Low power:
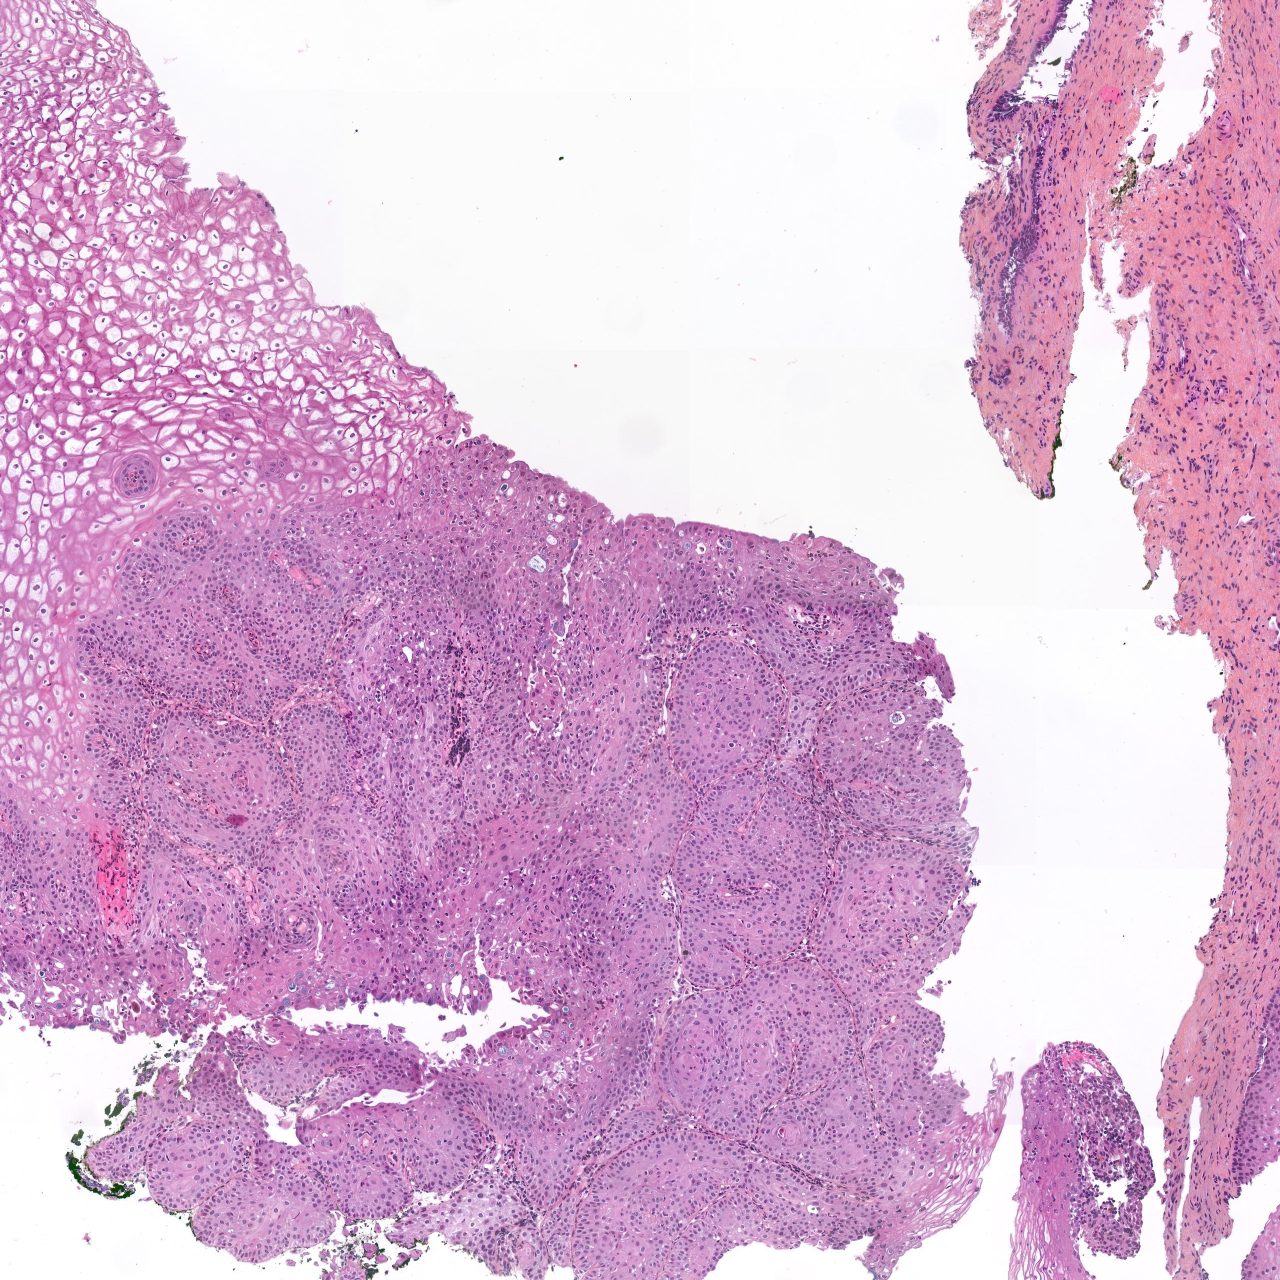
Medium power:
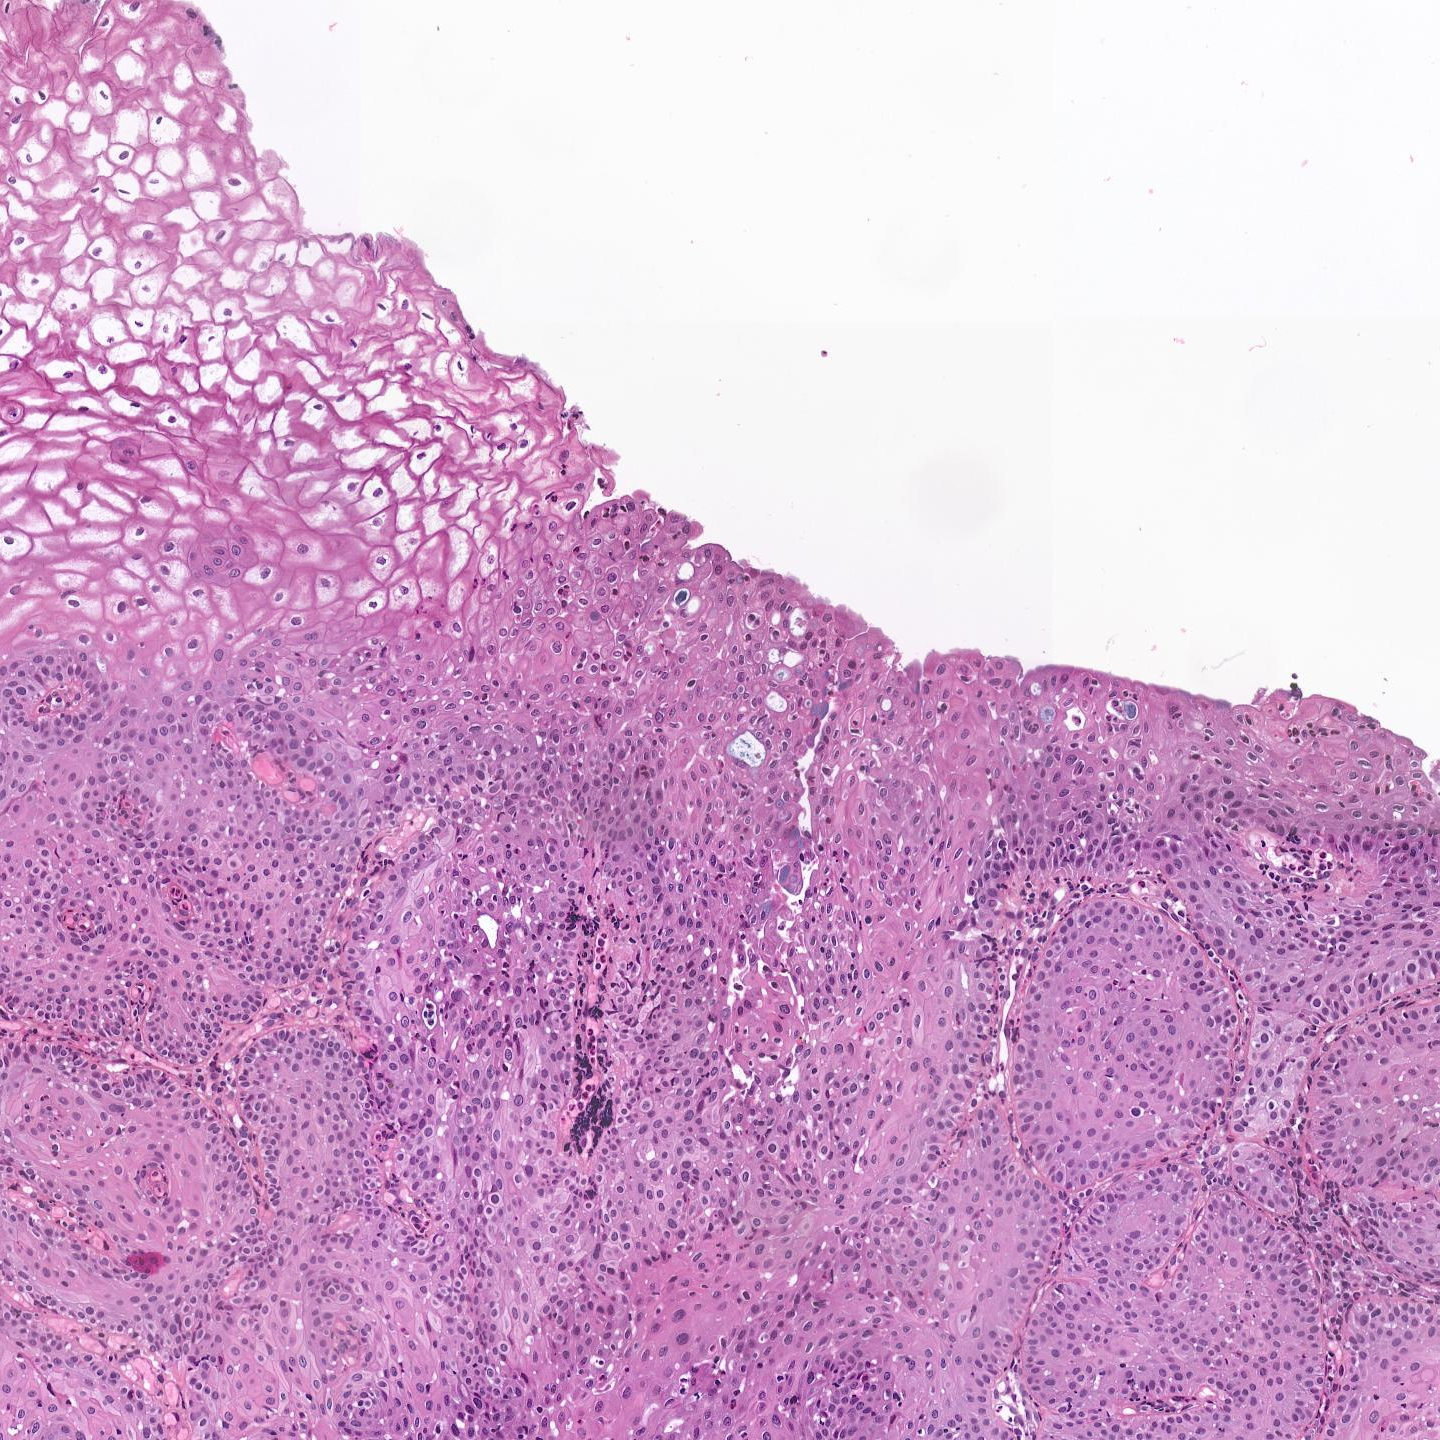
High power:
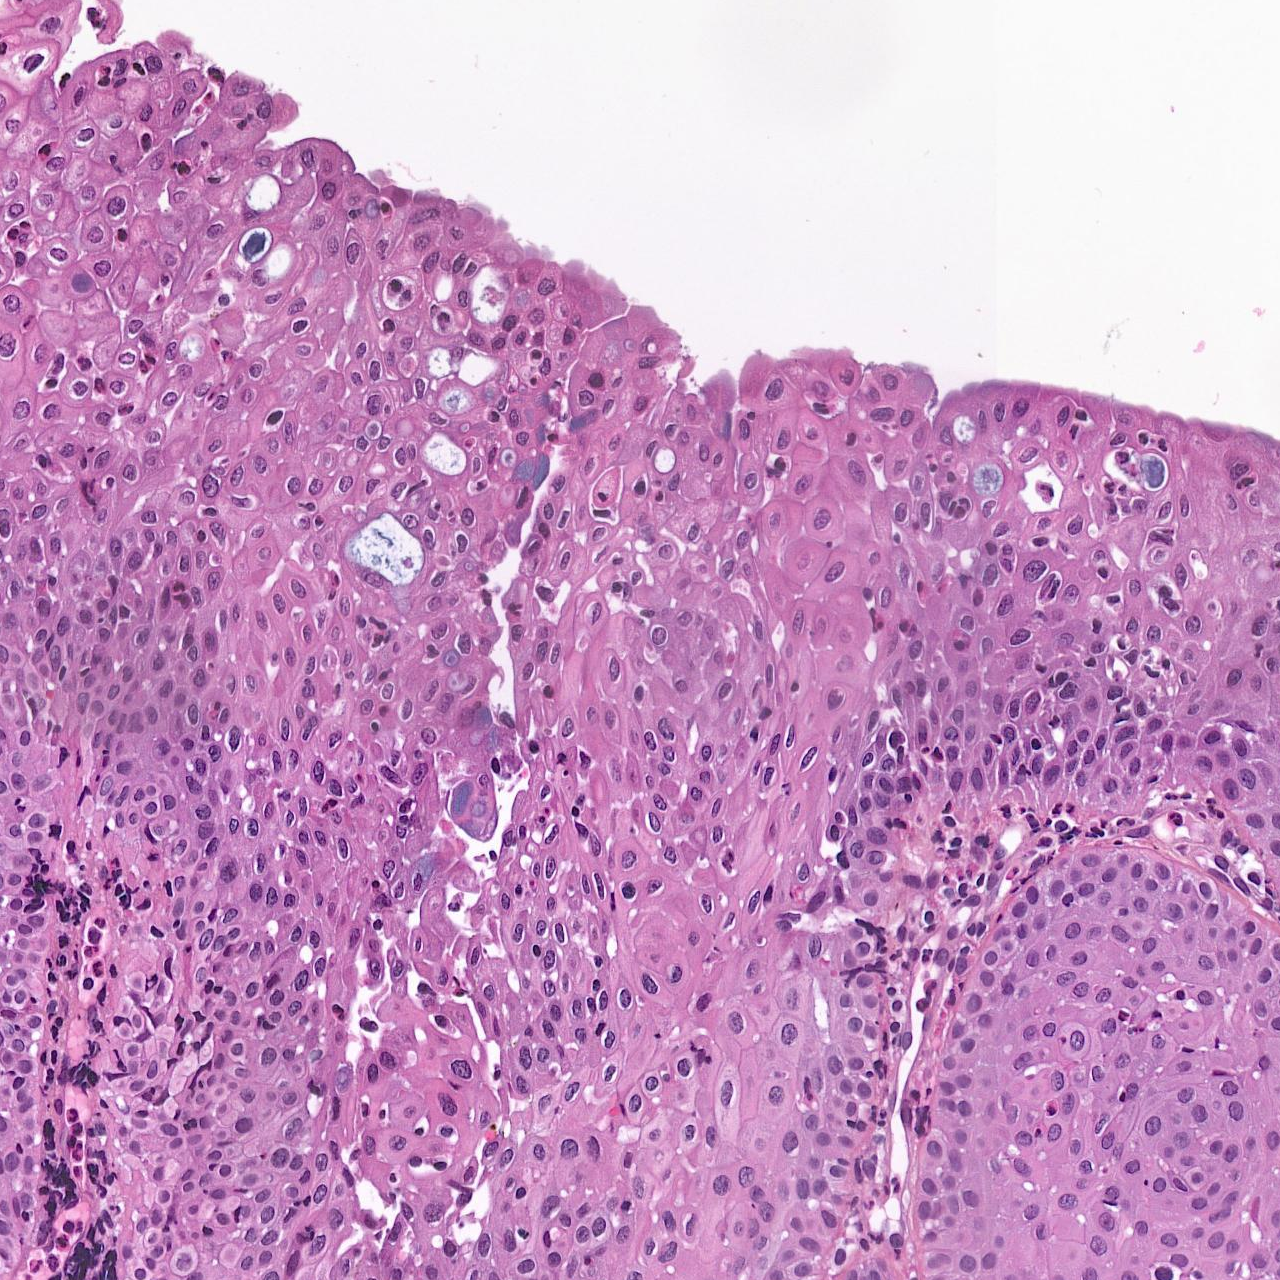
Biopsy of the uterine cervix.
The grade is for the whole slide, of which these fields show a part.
LSIL (low-grade squamous intraepithelial lesion).